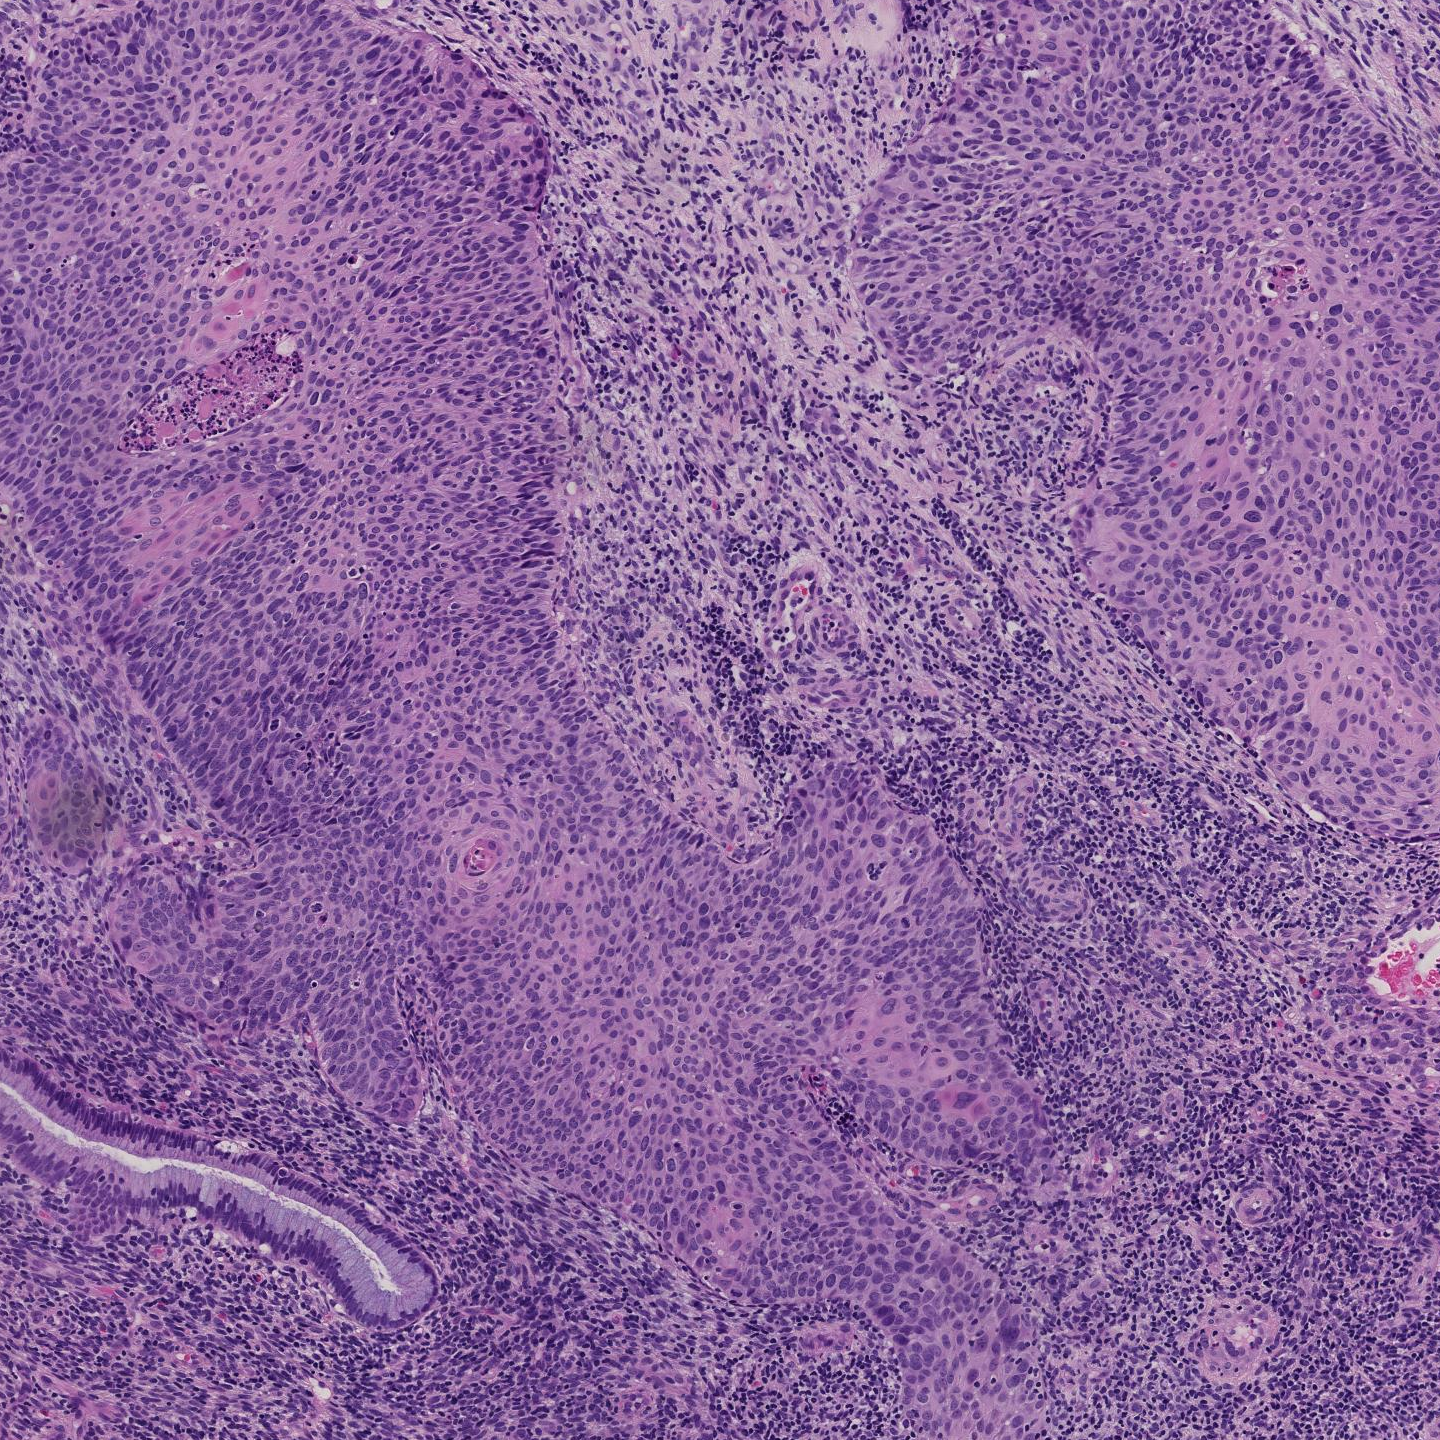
Cervical biopsy.
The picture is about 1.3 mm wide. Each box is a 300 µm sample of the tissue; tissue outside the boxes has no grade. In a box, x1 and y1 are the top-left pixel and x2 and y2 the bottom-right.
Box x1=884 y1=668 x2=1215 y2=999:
Invasive squamous carcinoma.
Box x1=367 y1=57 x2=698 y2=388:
Invasive squamous carcinoma.